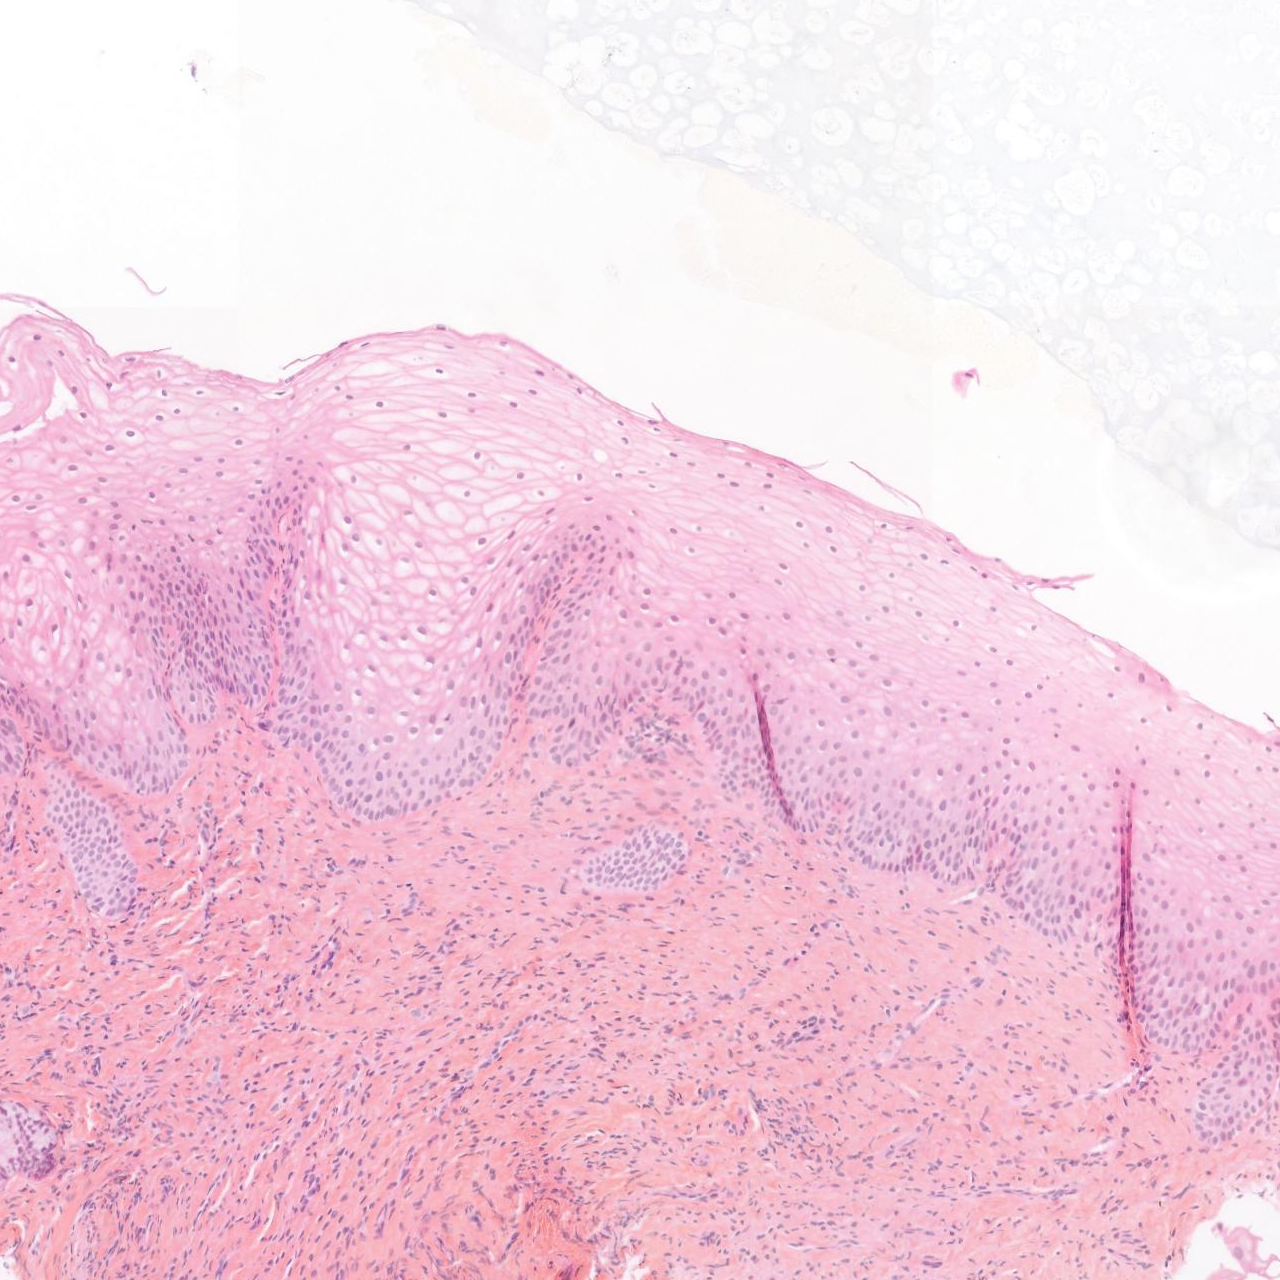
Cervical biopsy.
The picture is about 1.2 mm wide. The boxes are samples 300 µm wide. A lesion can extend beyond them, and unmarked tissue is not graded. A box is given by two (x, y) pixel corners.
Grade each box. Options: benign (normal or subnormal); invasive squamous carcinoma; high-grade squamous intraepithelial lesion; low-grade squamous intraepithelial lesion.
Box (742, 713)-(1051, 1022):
Benign (normal or subnormal).